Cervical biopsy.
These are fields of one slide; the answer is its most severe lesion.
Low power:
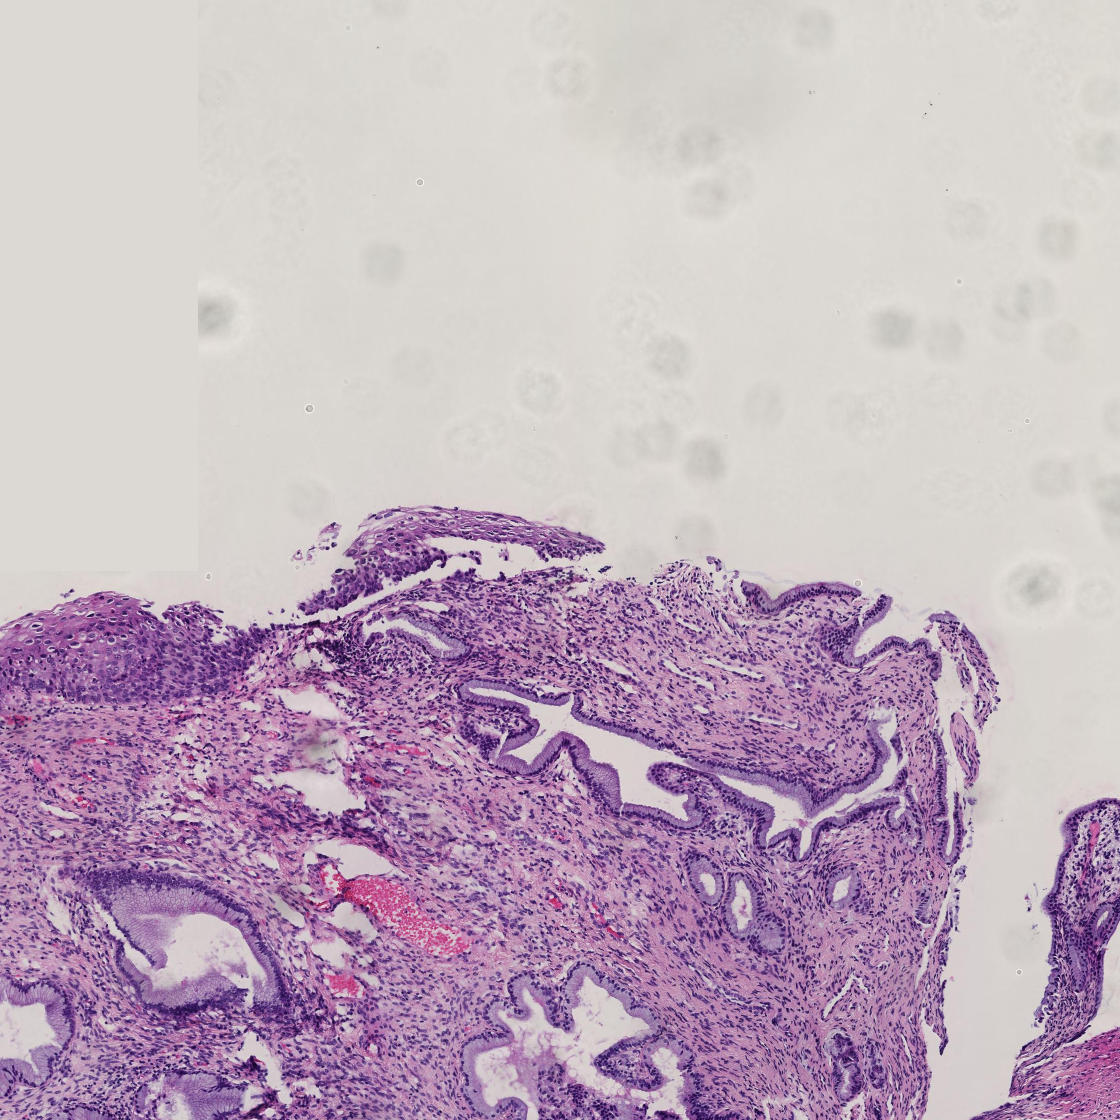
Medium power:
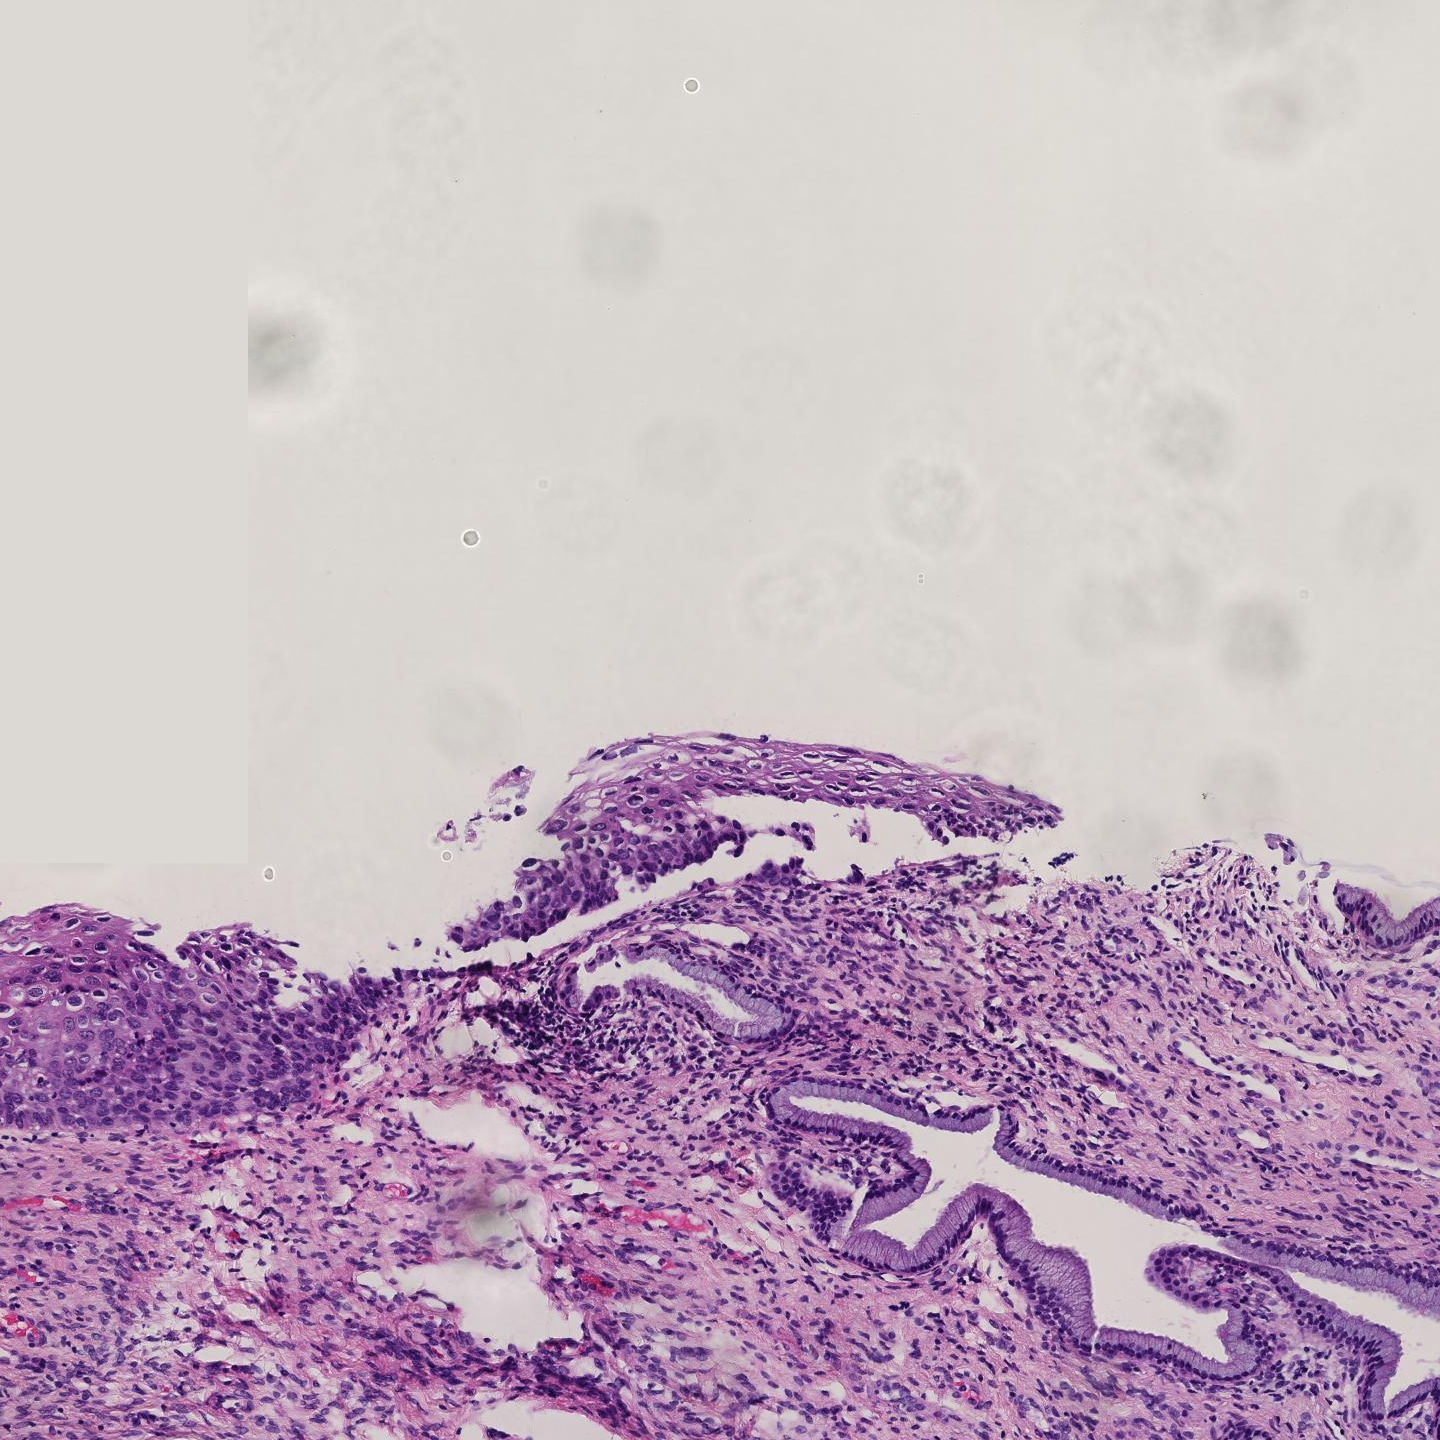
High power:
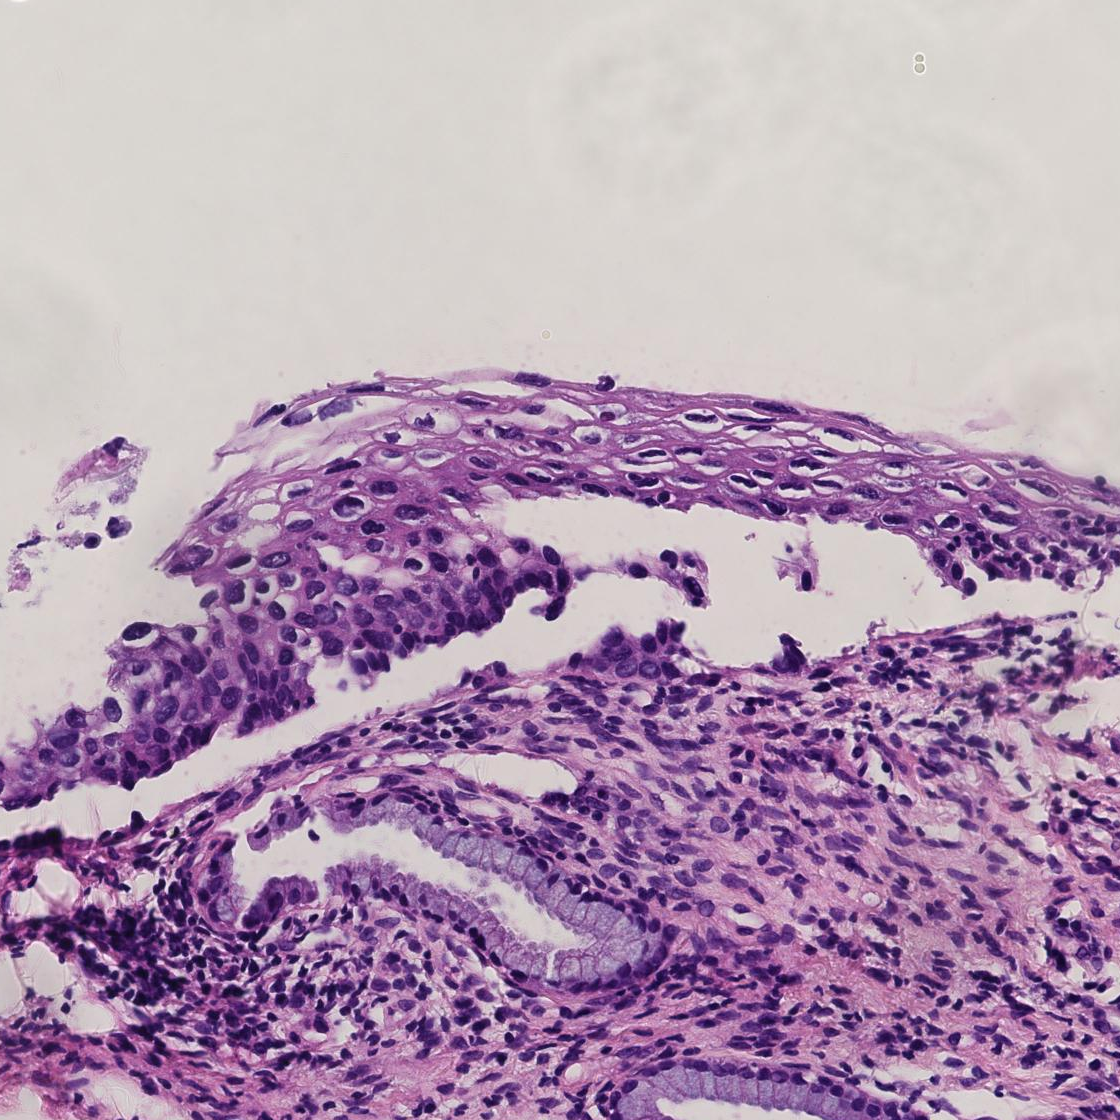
Slide grade: LSIL (low-grade squamous intraepithelial lesion).